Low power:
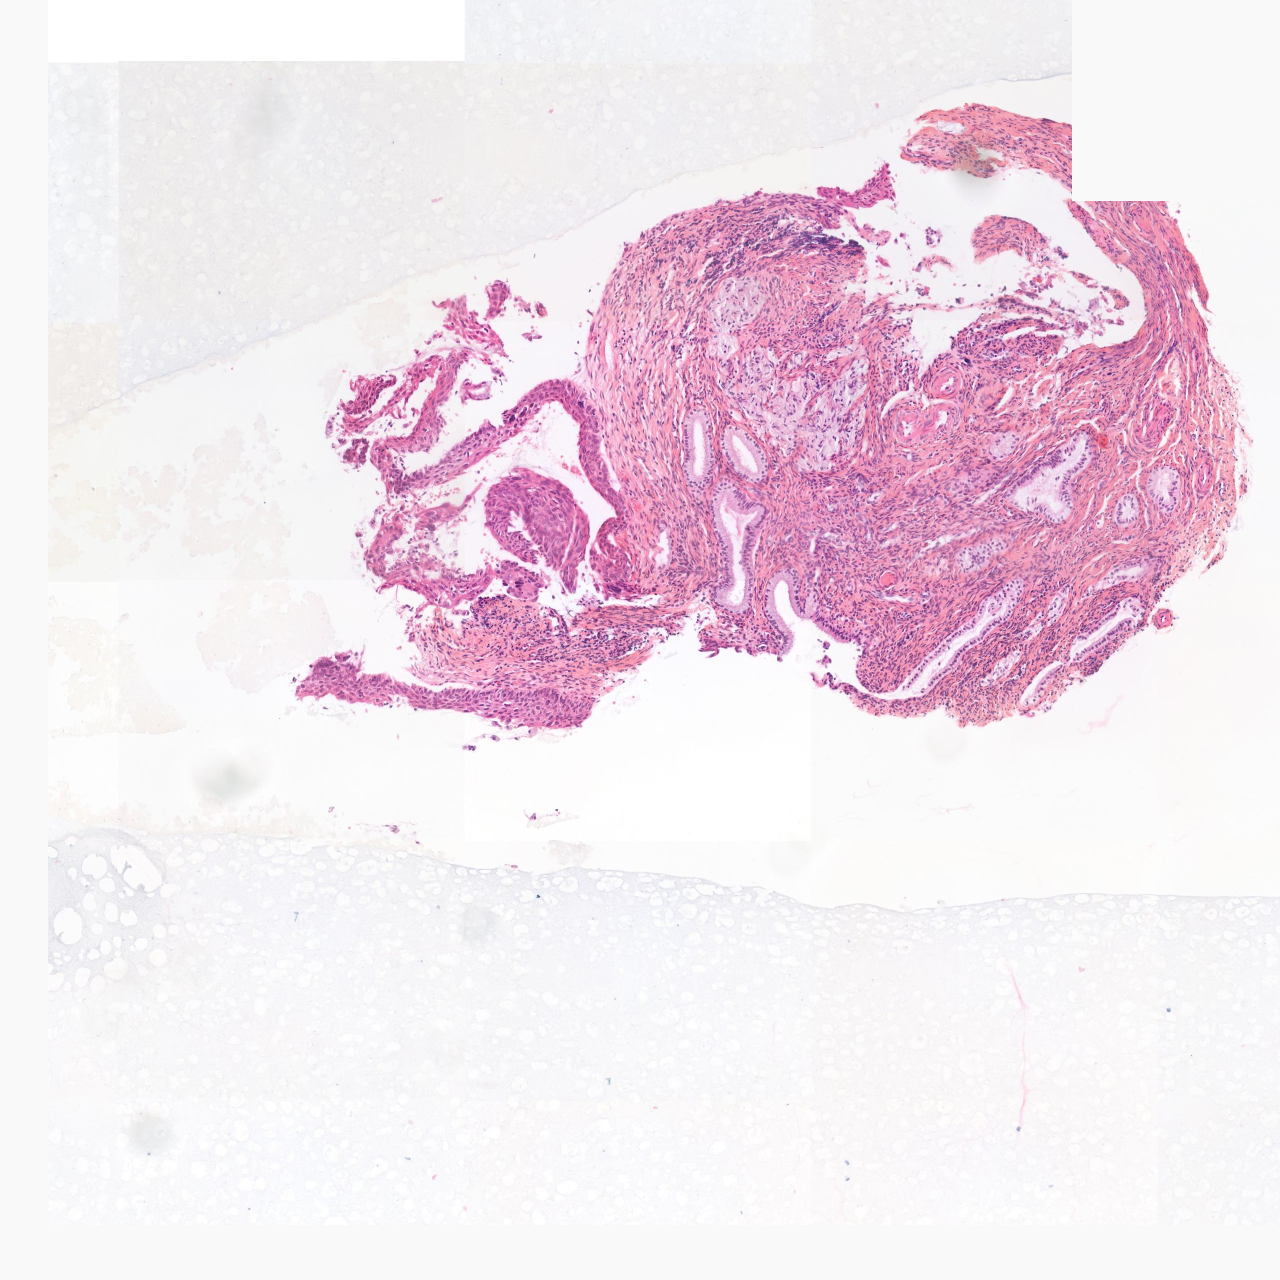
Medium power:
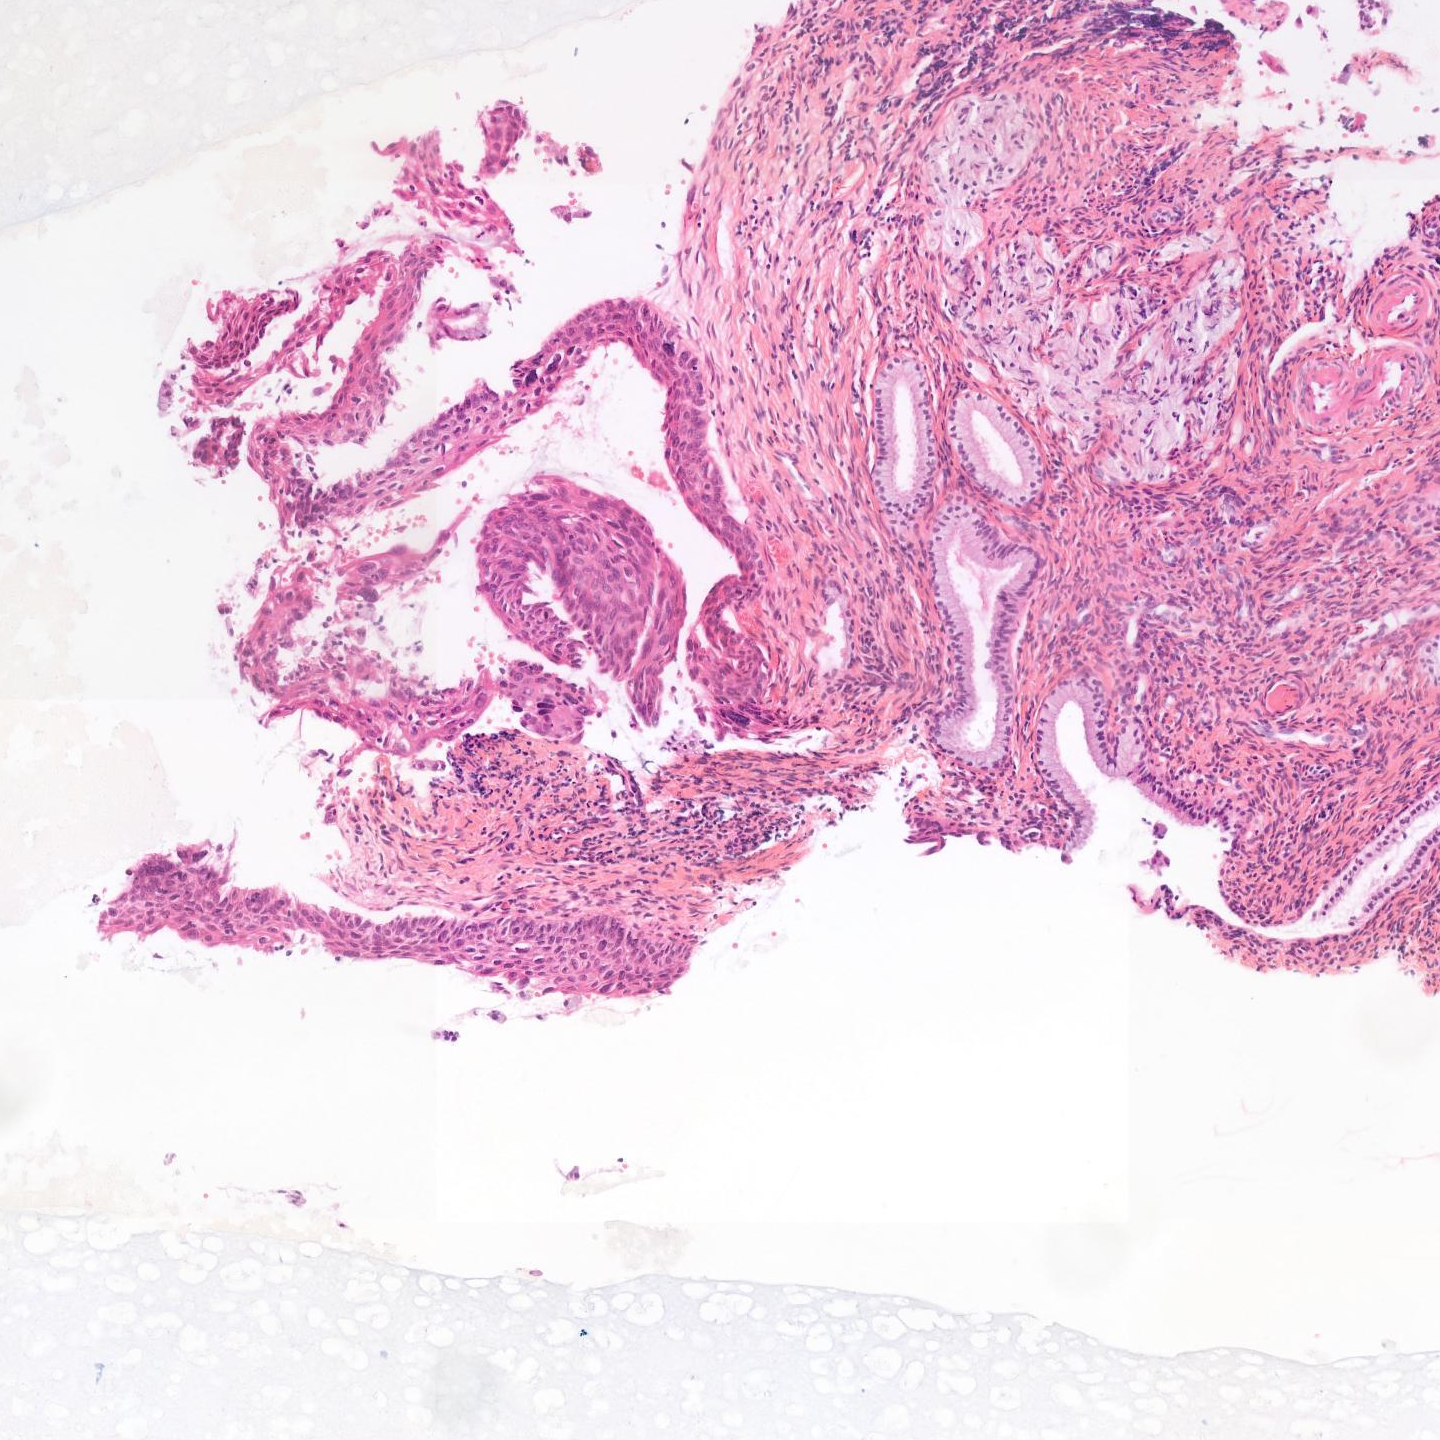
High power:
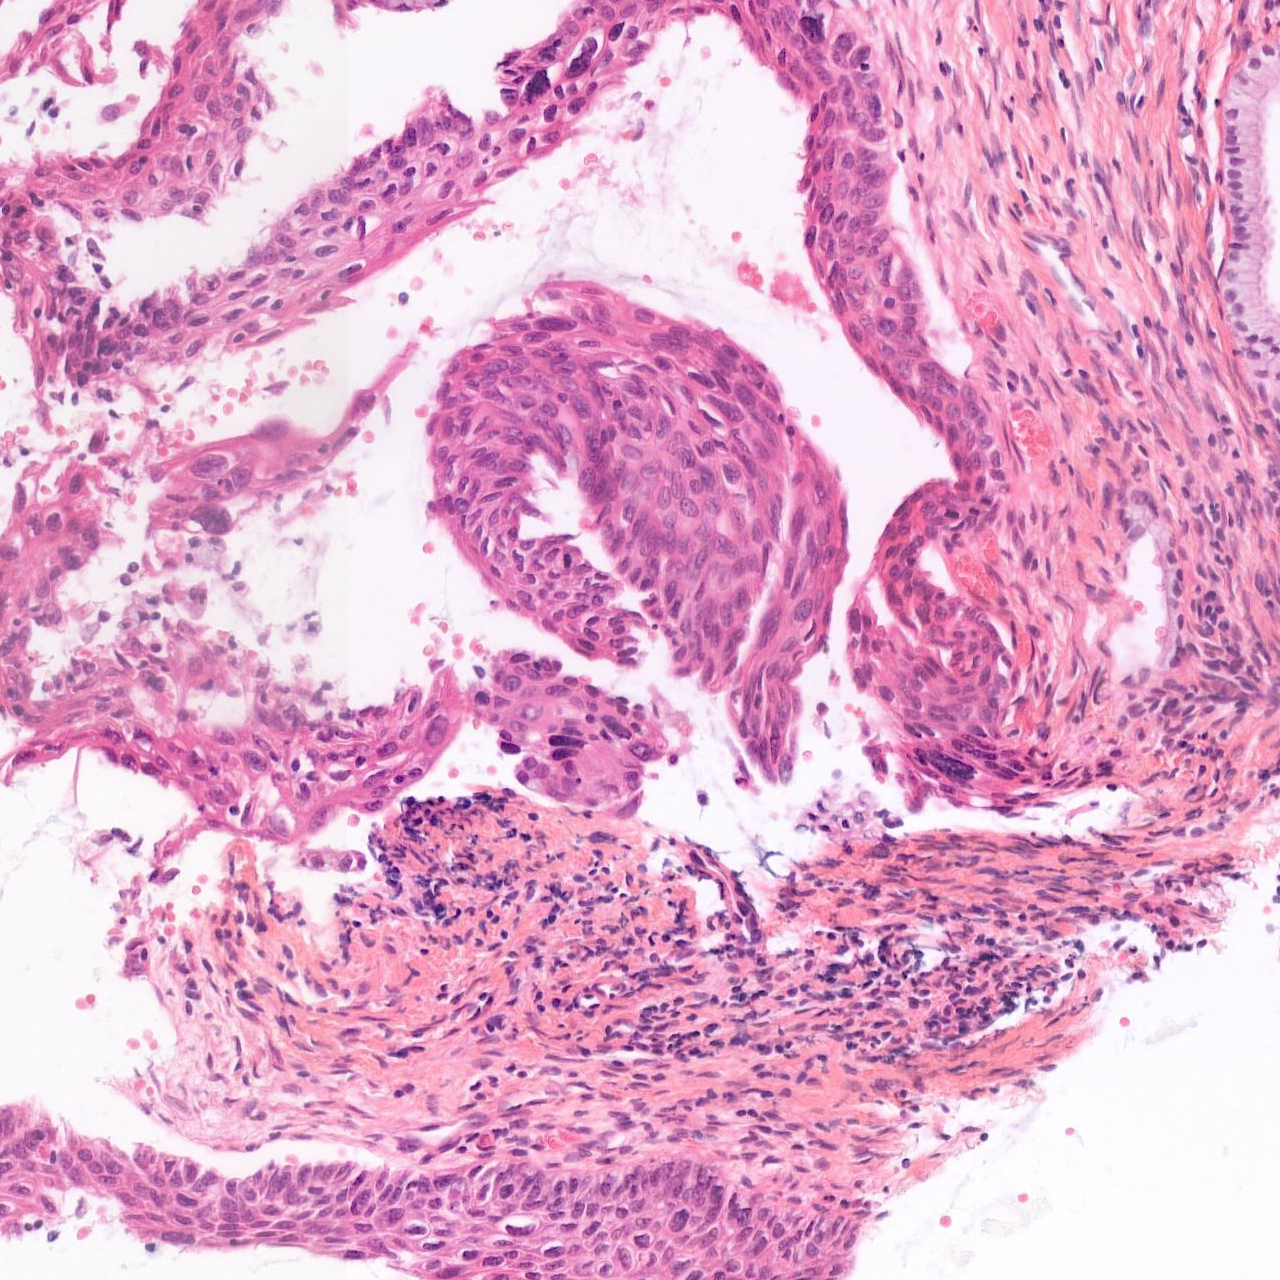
Biopsy of the uterine cervix.
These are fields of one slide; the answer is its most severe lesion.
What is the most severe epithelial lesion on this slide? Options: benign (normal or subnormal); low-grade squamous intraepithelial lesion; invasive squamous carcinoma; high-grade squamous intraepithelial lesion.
Invasive squamous carcinoma.